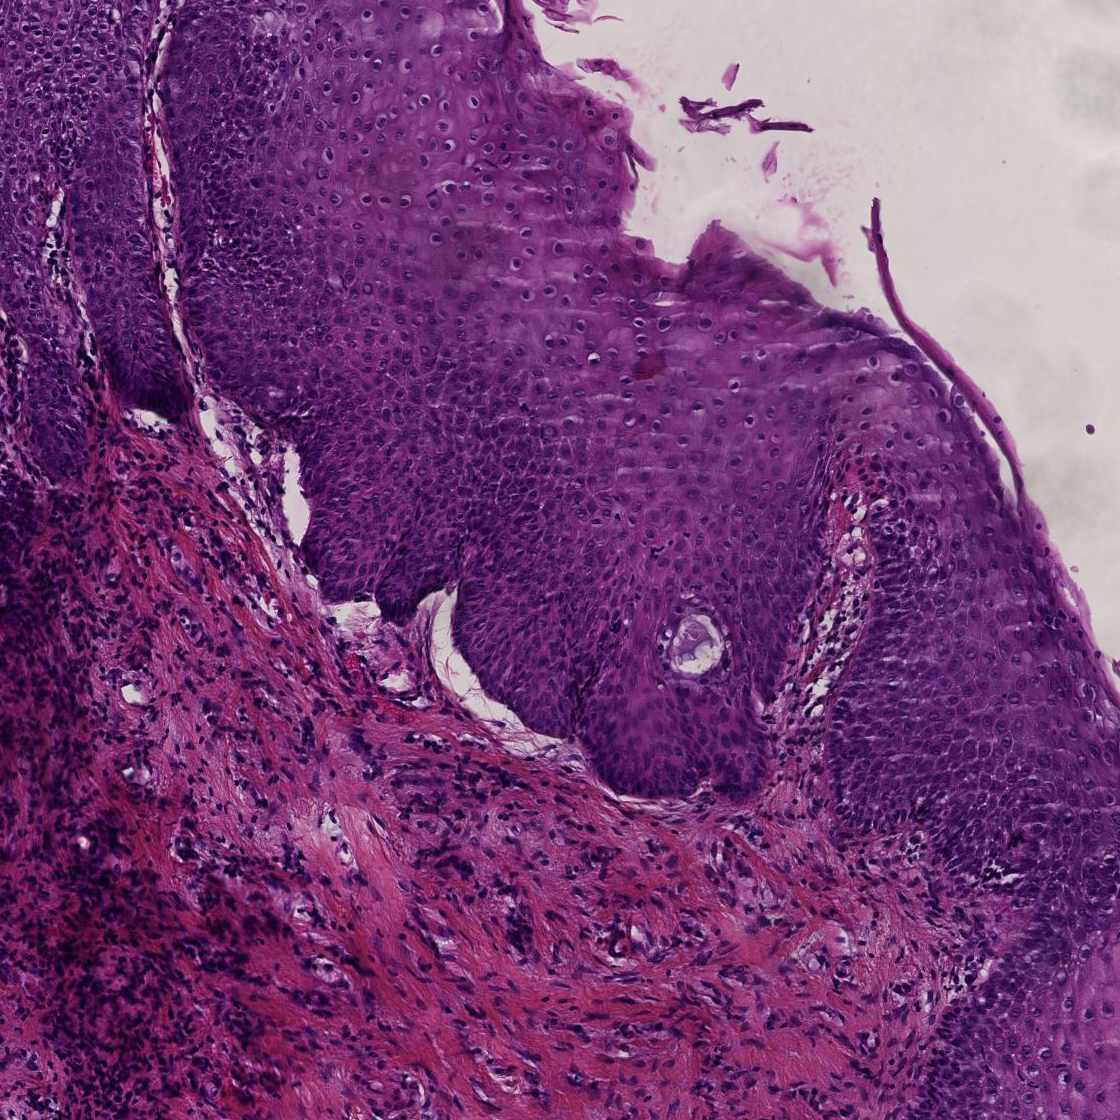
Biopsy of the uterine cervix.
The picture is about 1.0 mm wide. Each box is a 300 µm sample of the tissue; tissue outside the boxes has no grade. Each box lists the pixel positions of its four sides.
HSIL (high-grade squamous intraepithelial lesion): left=59, top=141, right=390, bottom=472; left=320, top=478, right=651, bottom=809; left=747, top=630, right=1078, bottom=961